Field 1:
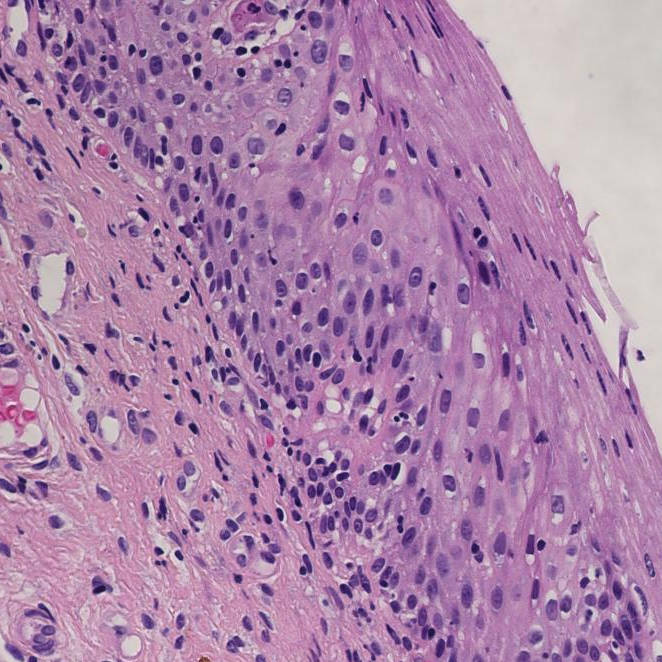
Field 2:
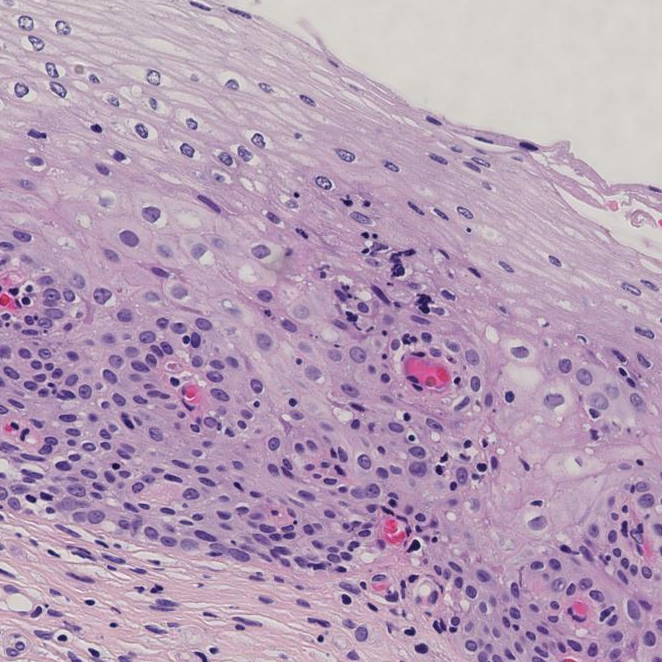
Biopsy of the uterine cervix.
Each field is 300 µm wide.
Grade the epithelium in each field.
Field 1: benign (normal or subnormal).
Field 2: benign (normal or subnormal).